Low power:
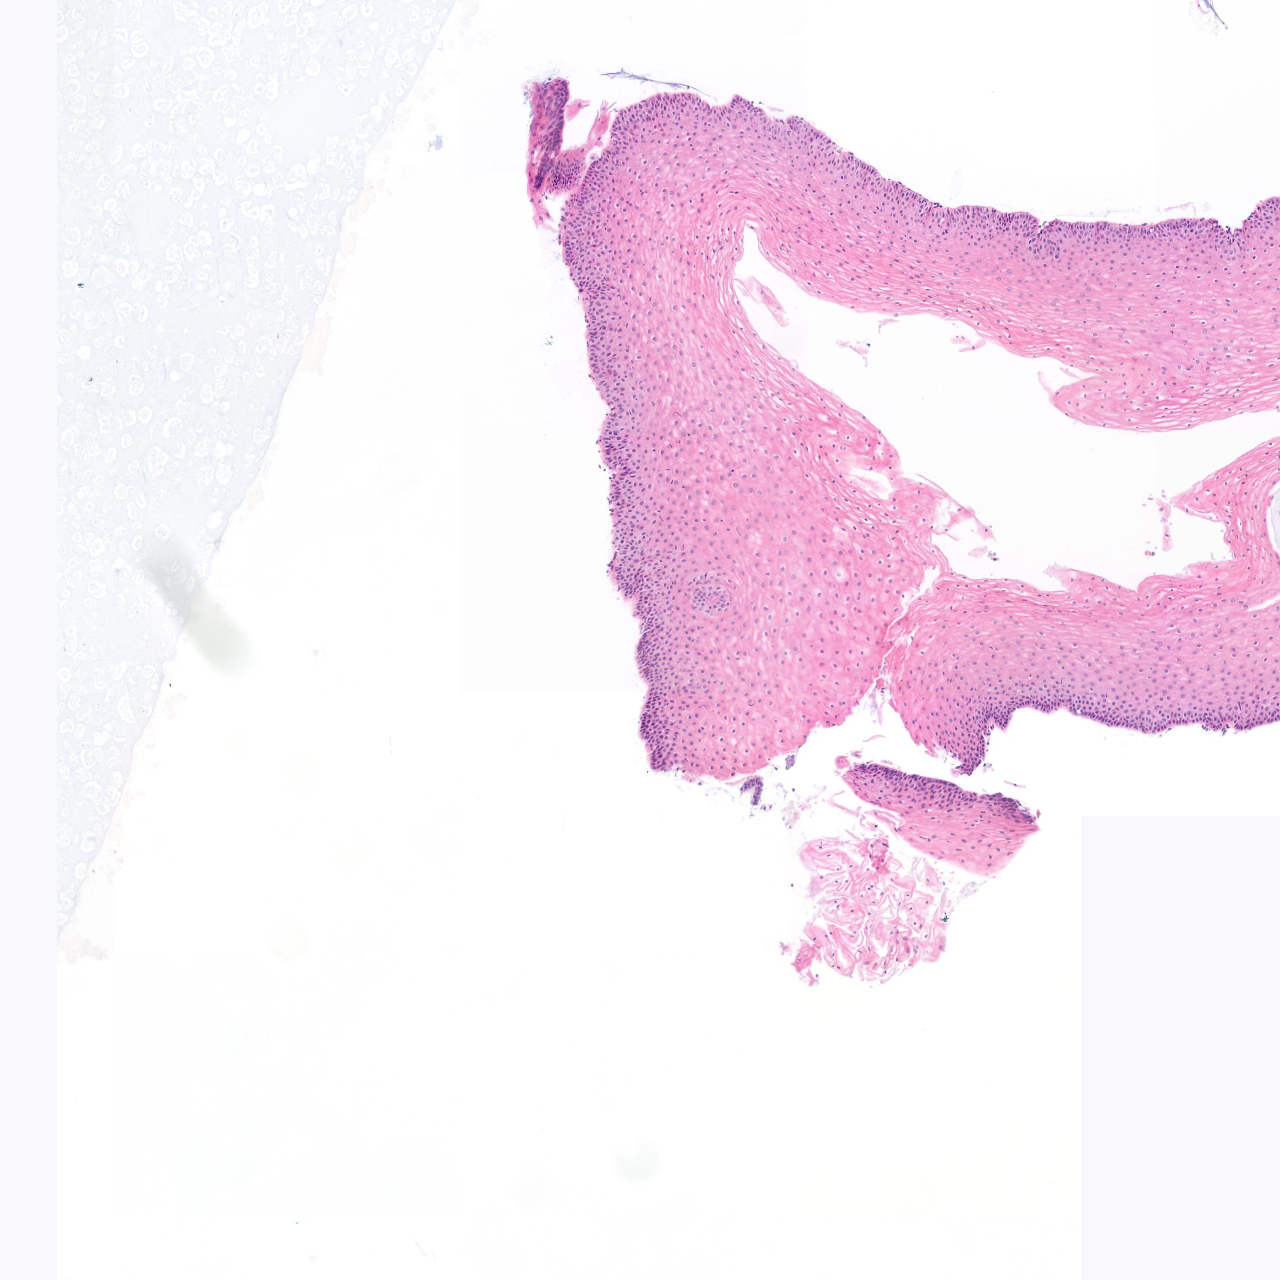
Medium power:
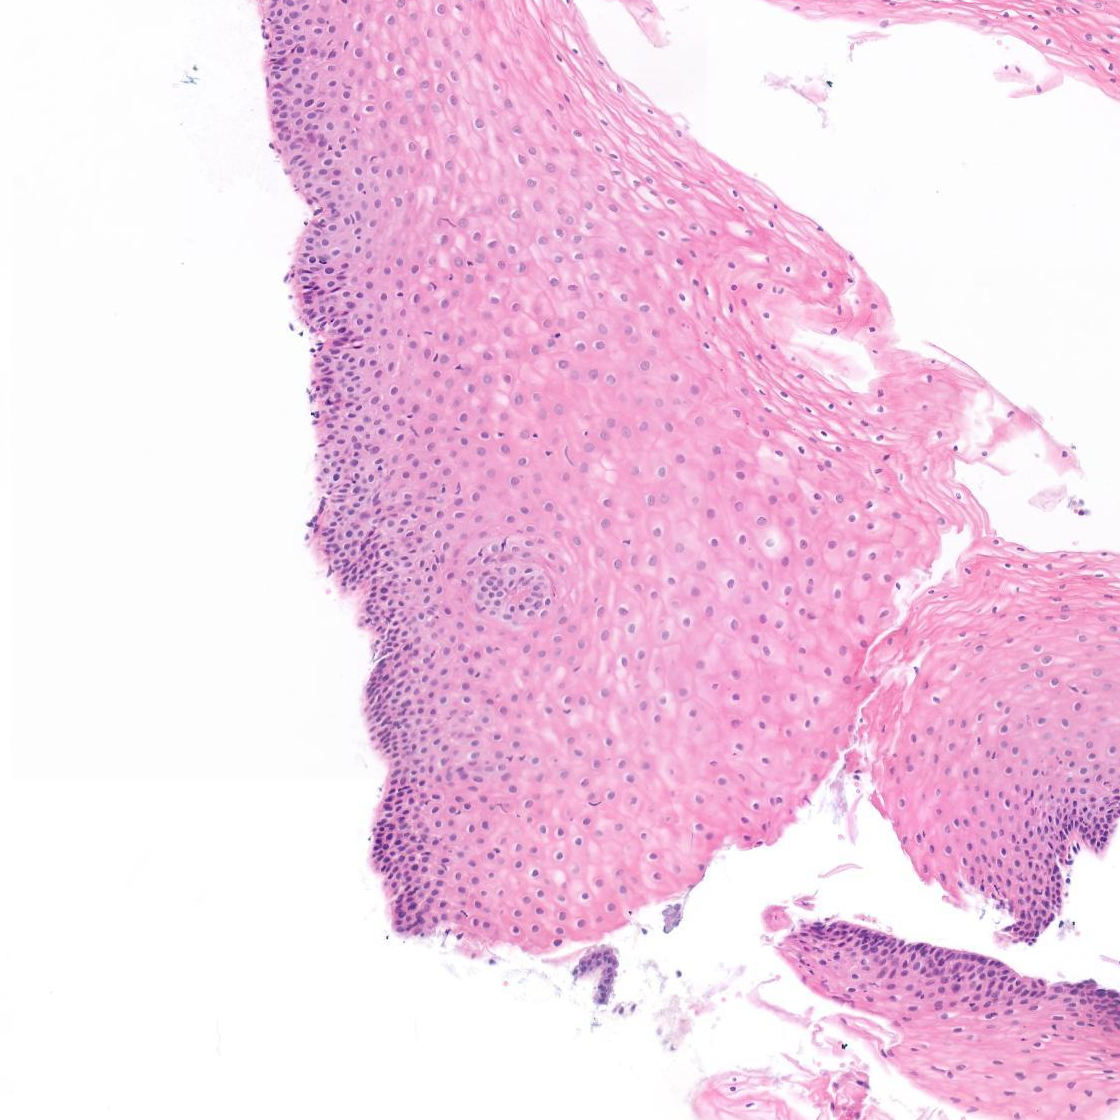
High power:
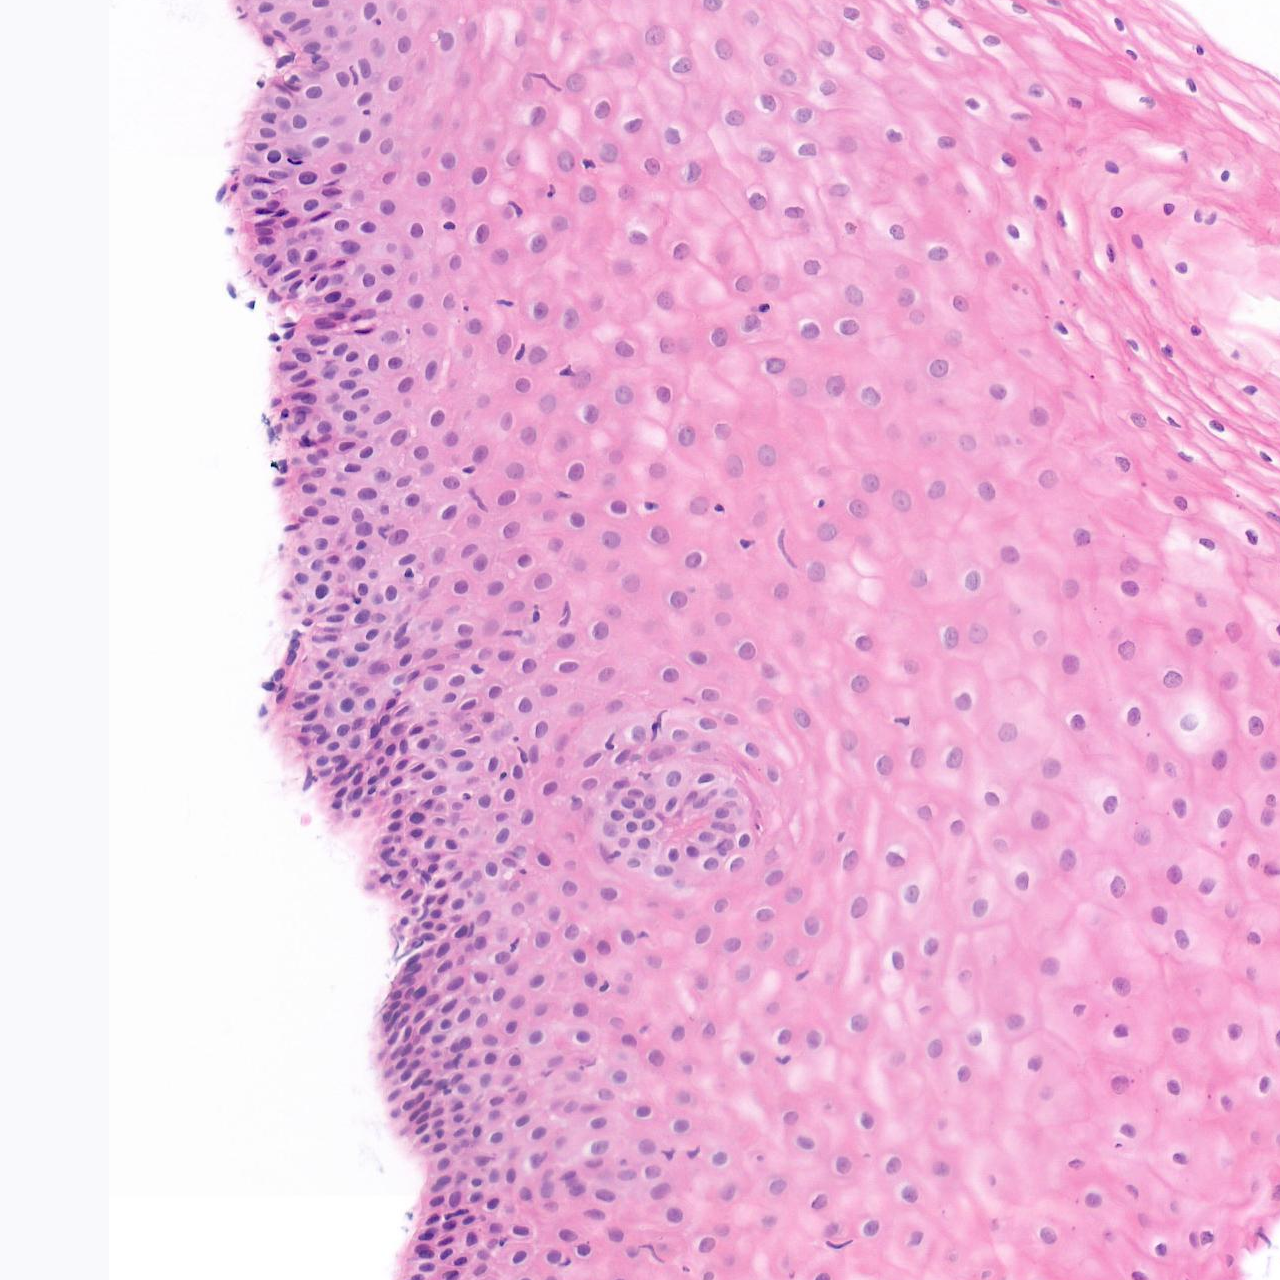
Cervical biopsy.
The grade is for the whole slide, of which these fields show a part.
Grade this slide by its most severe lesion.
Slide grade: benign (normal or subnormal).